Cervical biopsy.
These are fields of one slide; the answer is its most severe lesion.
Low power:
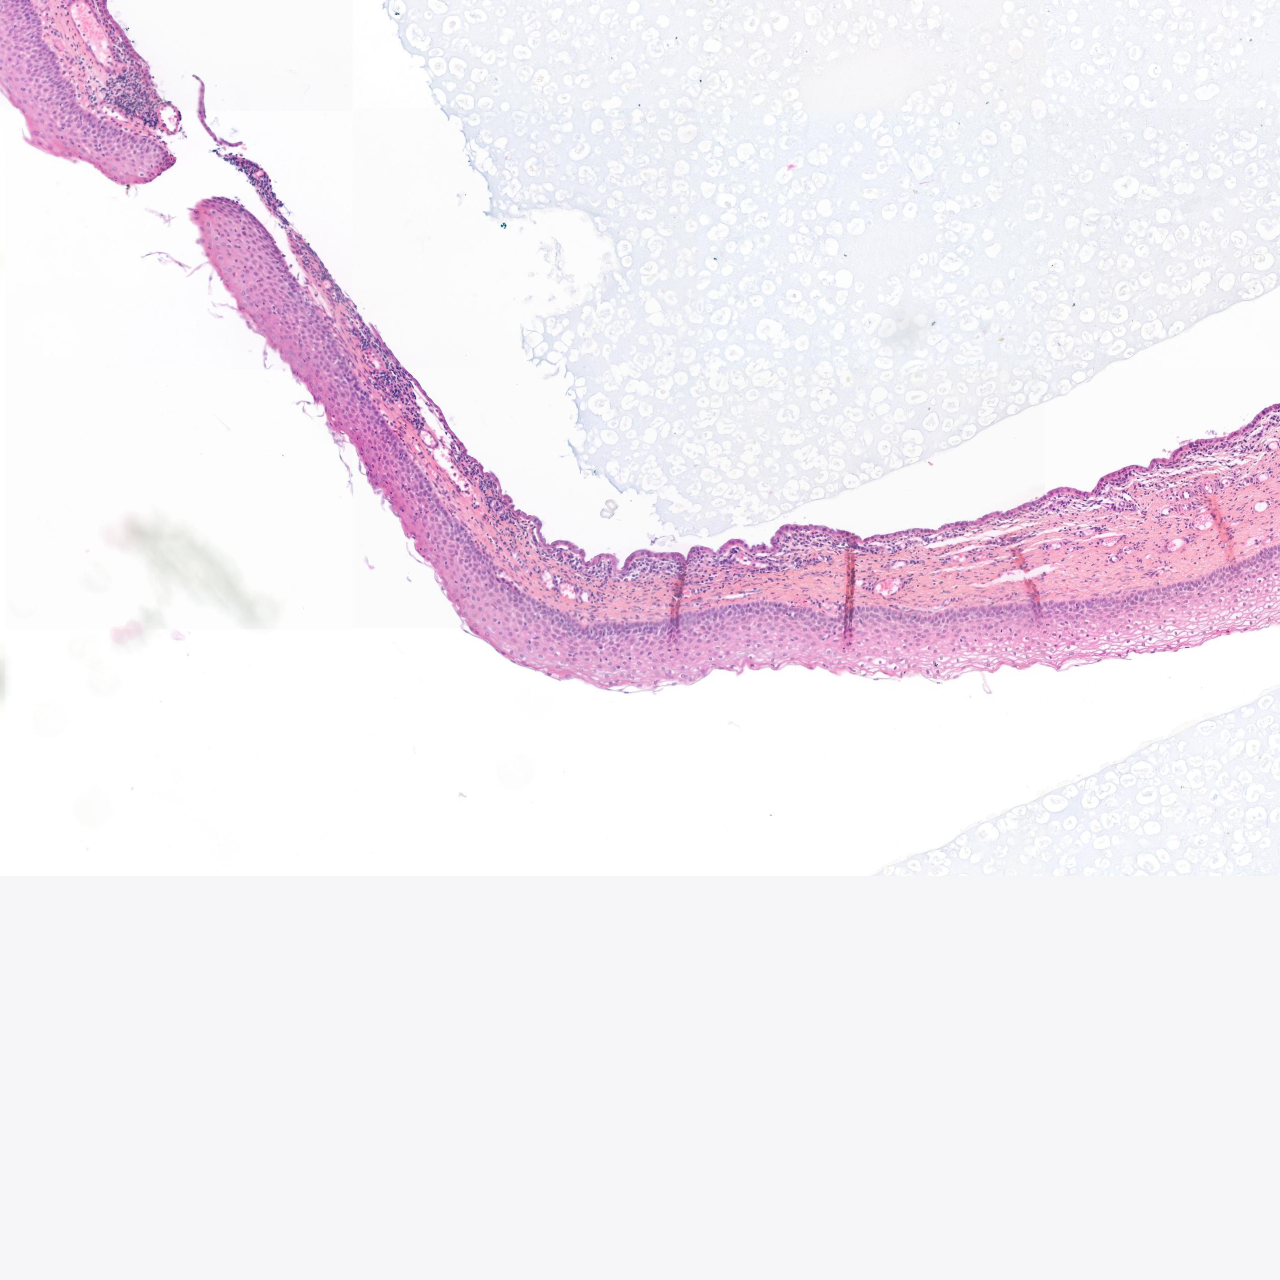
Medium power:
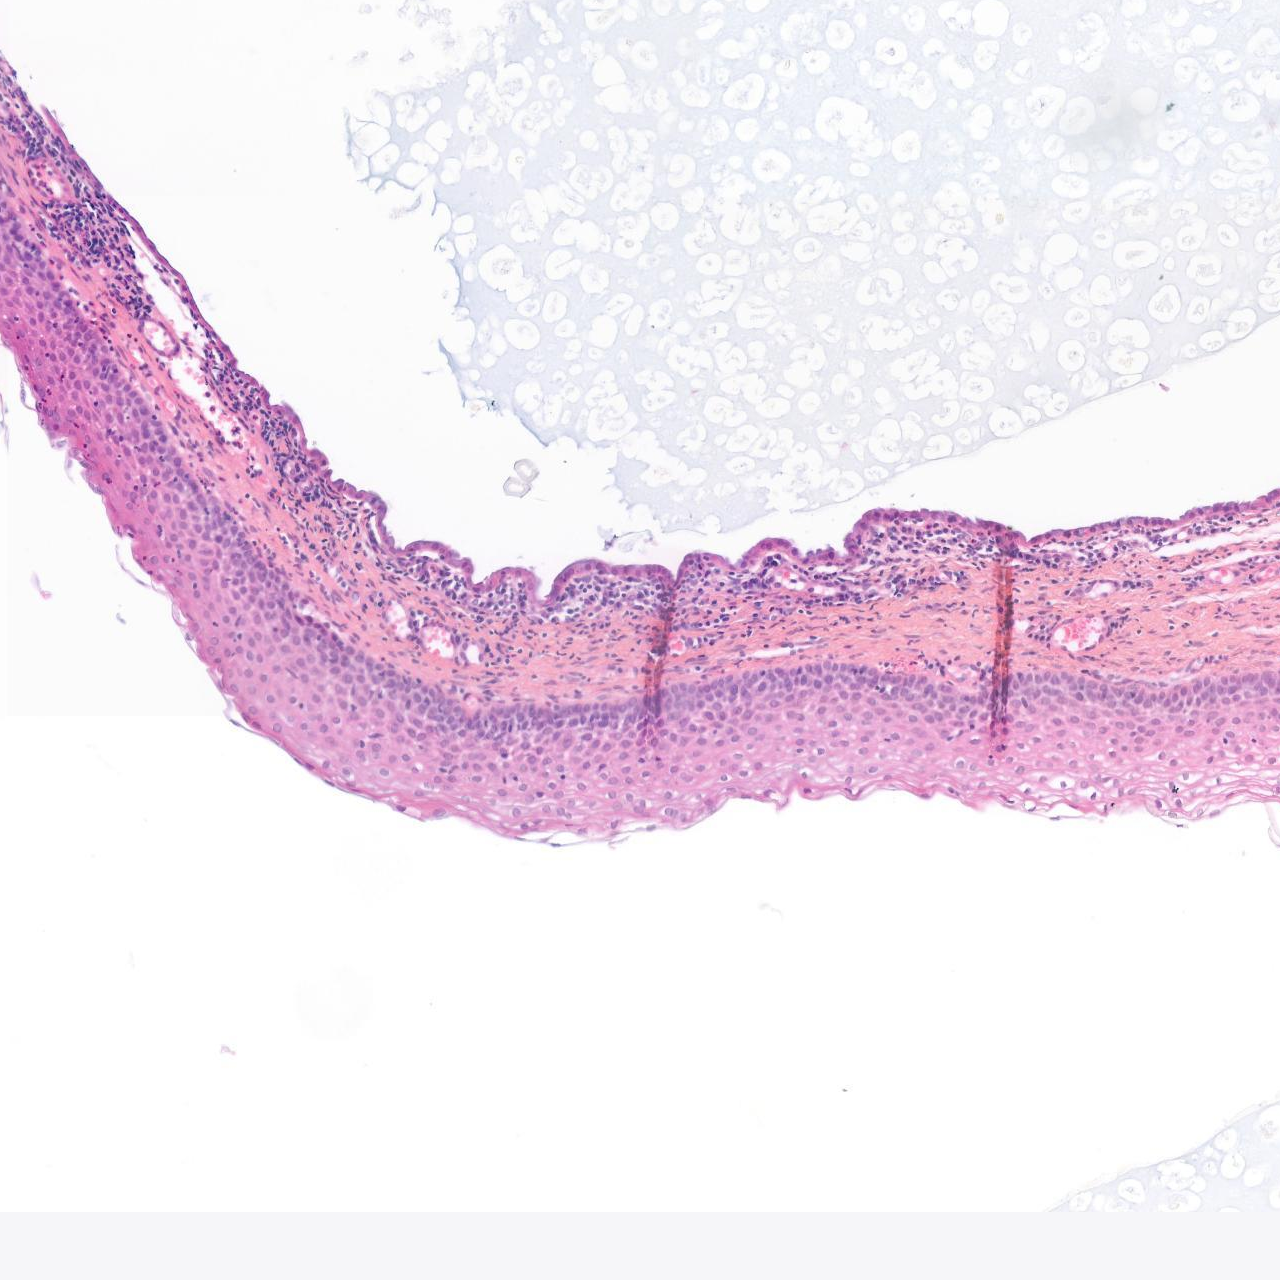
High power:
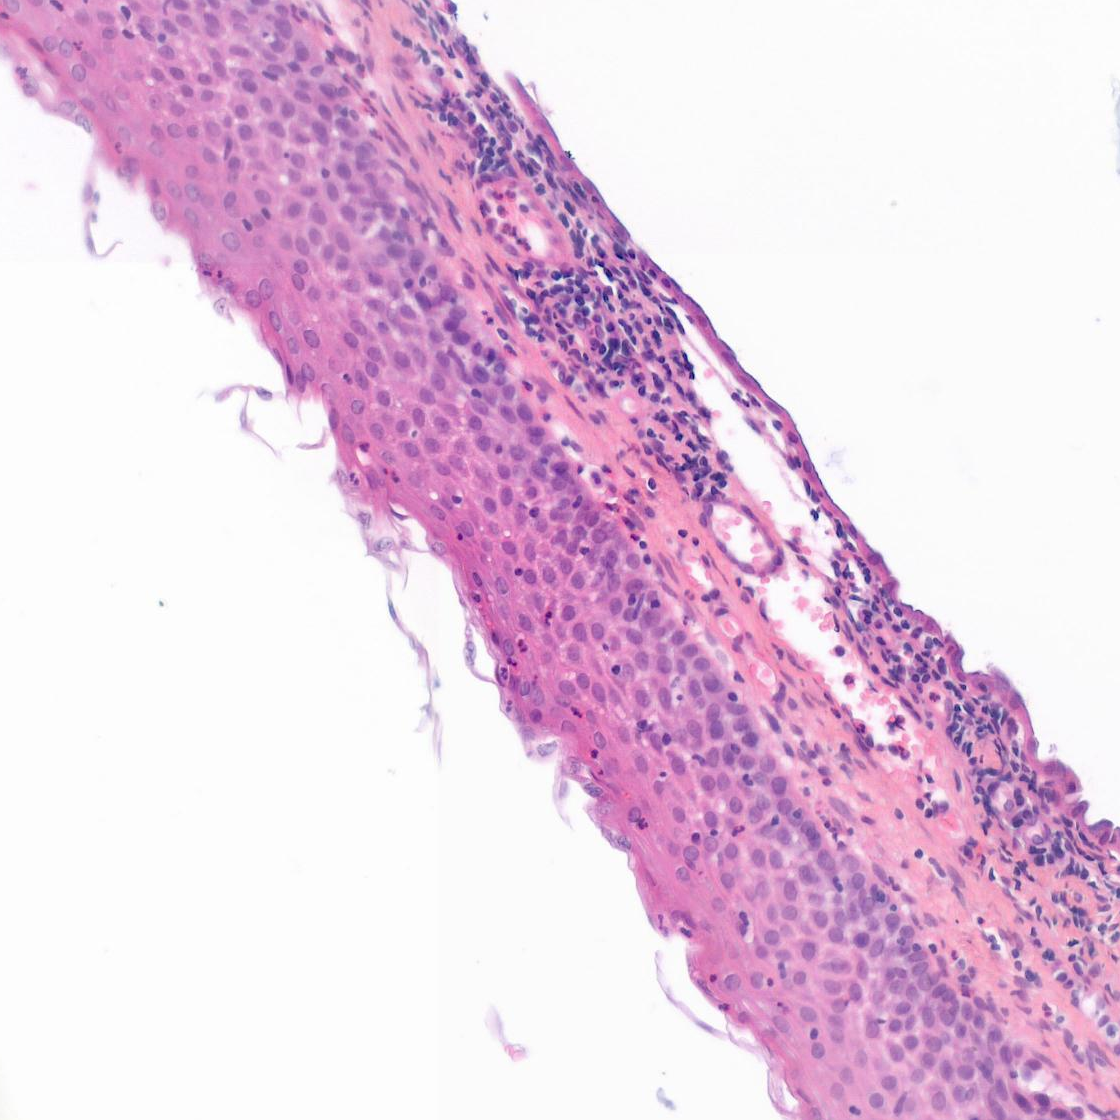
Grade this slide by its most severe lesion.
Most severe finding on the slide: benign (normal or subnormal).